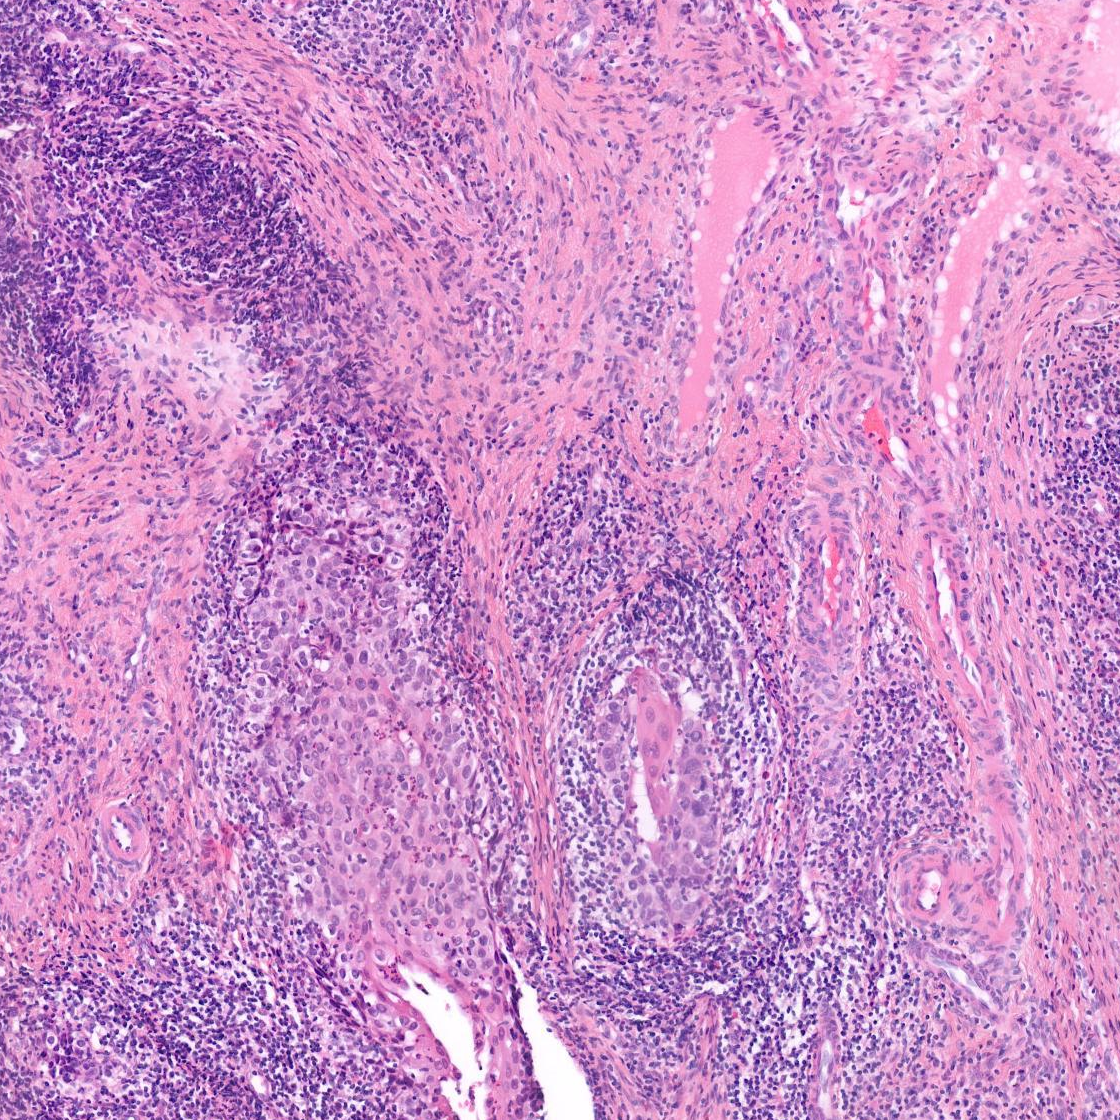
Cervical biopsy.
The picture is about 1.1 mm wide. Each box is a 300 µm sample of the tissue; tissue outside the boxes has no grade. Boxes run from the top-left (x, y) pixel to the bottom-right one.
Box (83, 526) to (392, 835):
Invasive cancer (squamous carcinoma).
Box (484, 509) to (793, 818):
Invasive cancer (squamous carcinoma).